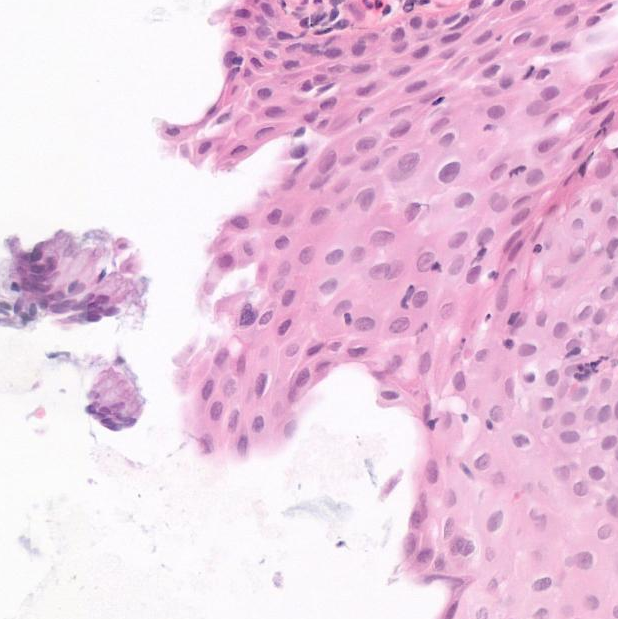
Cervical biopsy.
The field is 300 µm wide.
Low-grade squamous intraepithelial lesion.